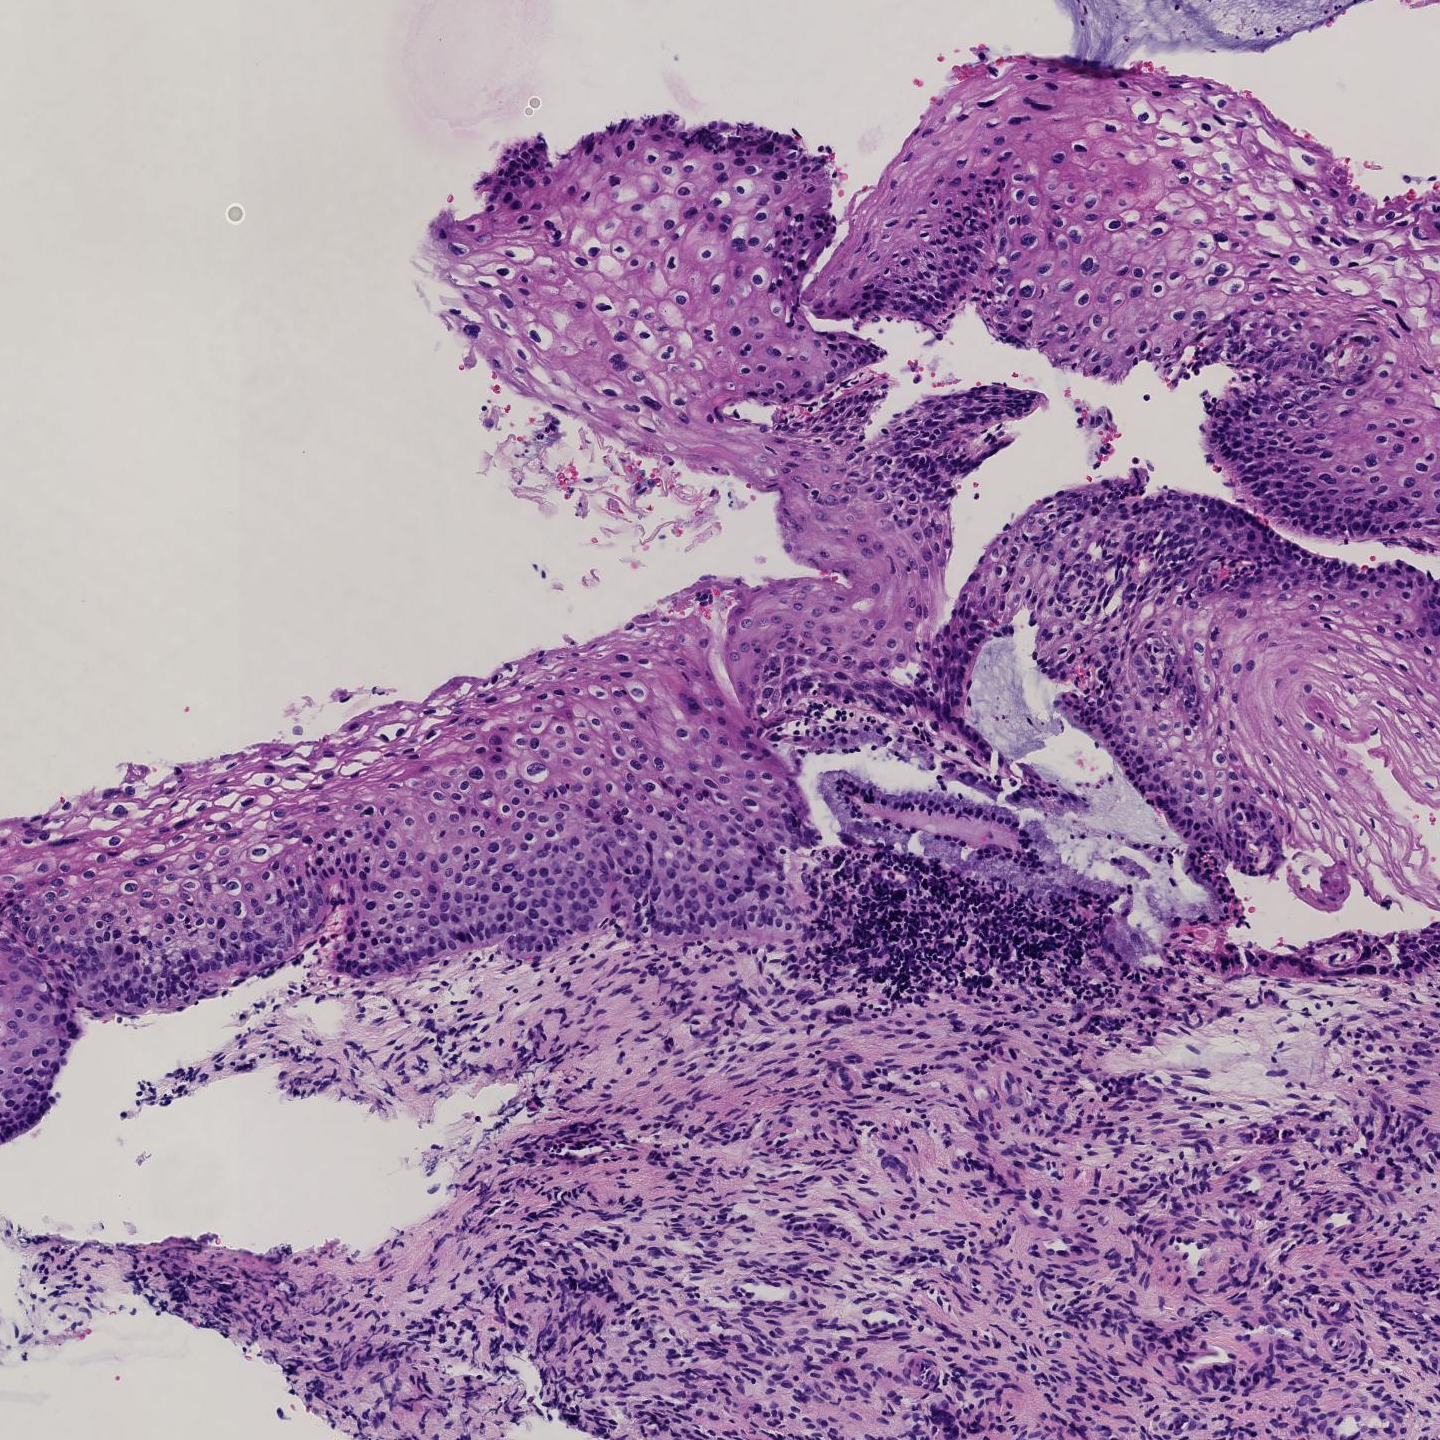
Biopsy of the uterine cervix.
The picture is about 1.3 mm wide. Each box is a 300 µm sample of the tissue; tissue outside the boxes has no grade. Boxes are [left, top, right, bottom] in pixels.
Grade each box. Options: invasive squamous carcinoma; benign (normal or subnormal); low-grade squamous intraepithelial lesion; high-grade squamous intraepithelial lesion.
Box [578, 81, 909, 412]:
Low-grade squamous intraepithelial lesion.
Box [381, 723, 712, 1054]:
Low-grade squamous intraepithelial lesion.
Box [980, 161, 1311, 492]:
Low-grade squamous intraepithelial lesion.